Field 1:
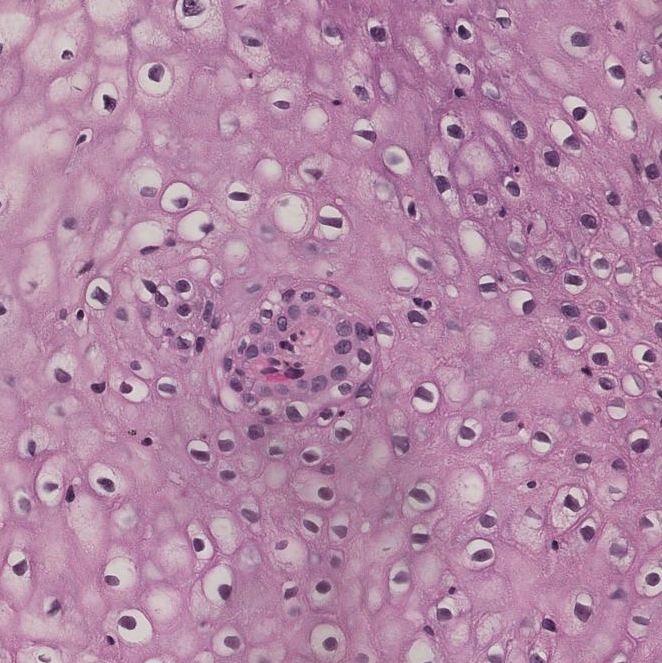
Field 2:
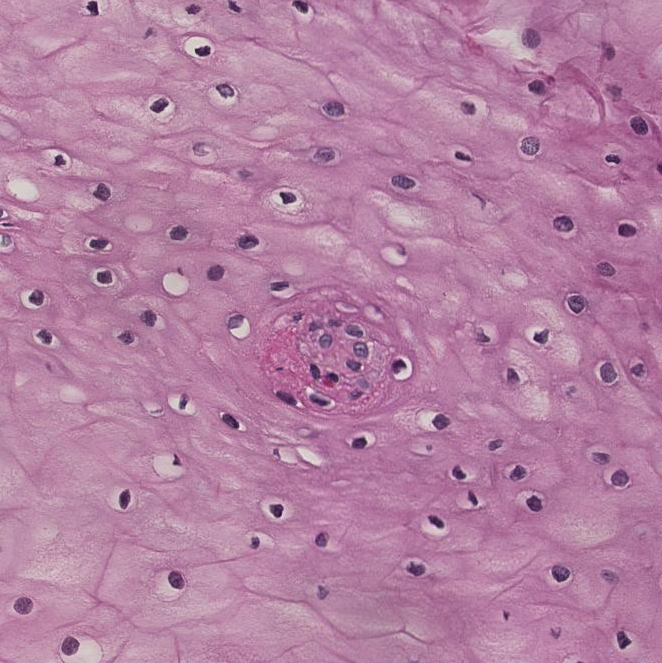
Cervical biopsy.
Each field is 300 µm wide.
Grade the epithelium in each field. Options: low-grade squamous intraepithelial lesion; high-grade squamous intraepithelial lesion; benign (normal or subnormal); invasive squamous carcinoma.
Field 1: benign (normal or subnormal).
Field 2: benign (normal or subnormal).